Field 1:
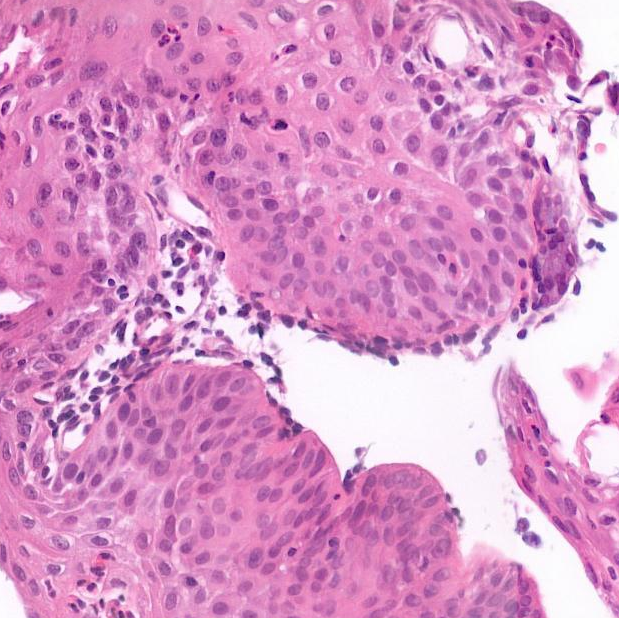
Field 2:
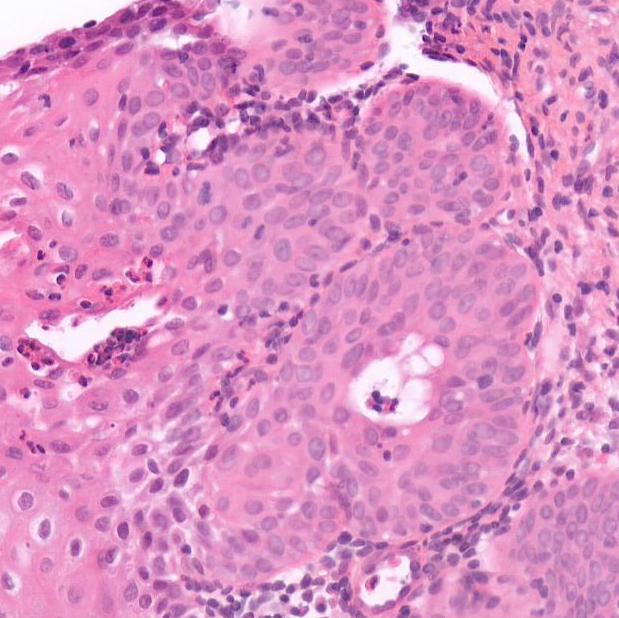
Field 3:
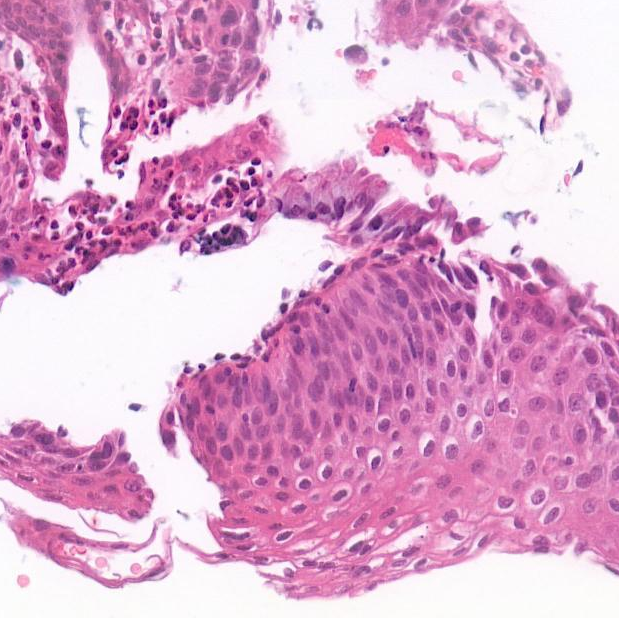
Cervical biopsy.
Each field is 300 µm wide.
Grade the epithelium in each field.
Field 1: LSIL (low-grade squamous intraepithelial lesion).
Field 2: LSIL (low-grade squamous intraepithelial lesion).
Field 3: LSIL (low-grade squamous intraepithelial lesion).